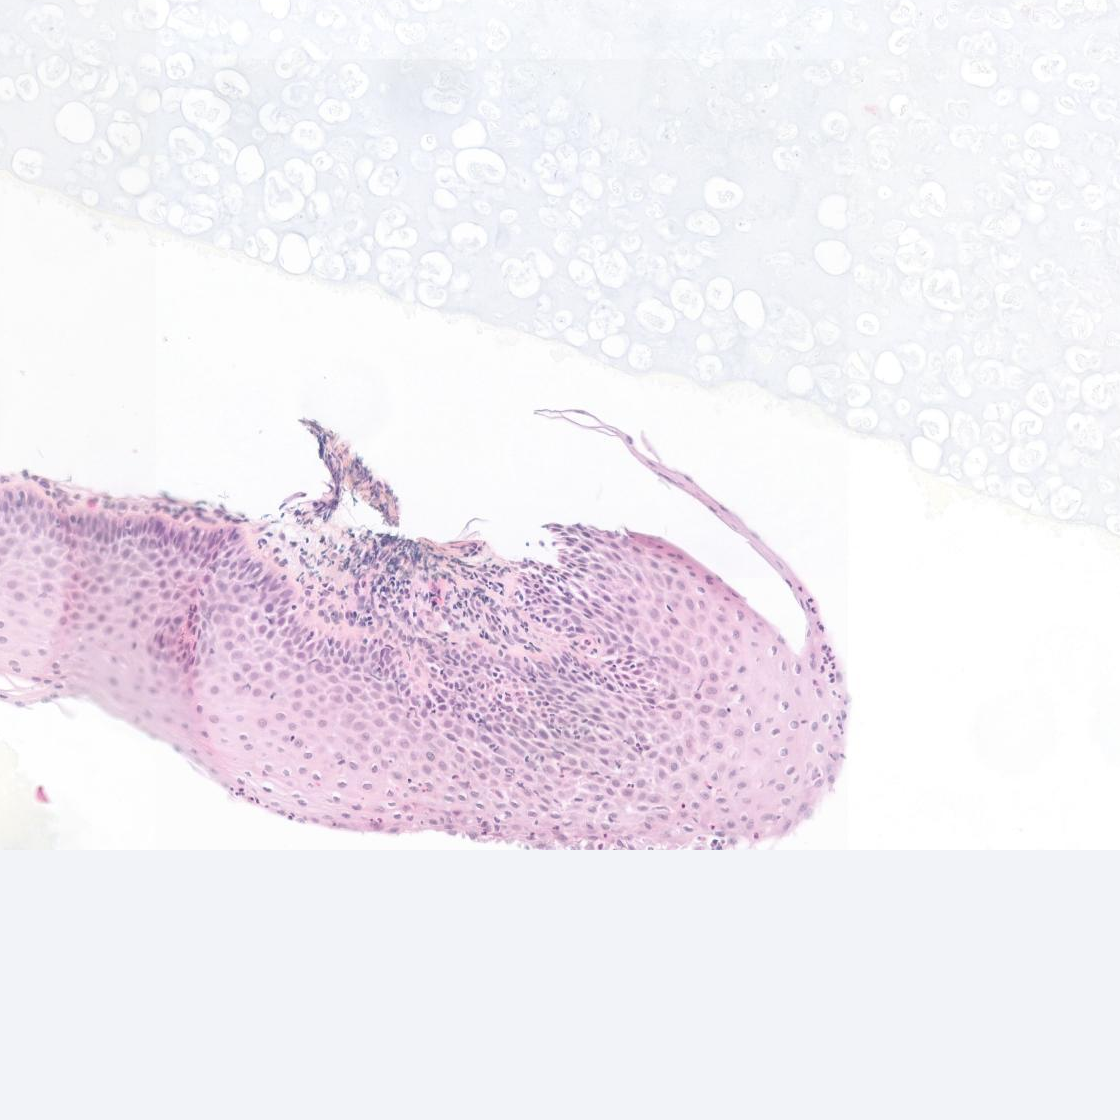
Cervical biopsy.
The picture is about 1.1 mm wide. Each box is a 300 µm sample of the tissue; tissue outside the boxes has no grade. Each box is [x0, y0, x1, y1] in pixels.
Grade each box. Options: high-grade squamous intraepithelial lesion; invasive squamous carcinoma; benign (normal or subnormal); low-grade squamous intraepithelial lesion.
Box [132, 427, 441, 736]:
Benign (normal or subnormal).
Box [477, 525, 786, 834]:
Benign (normal or subnormal).